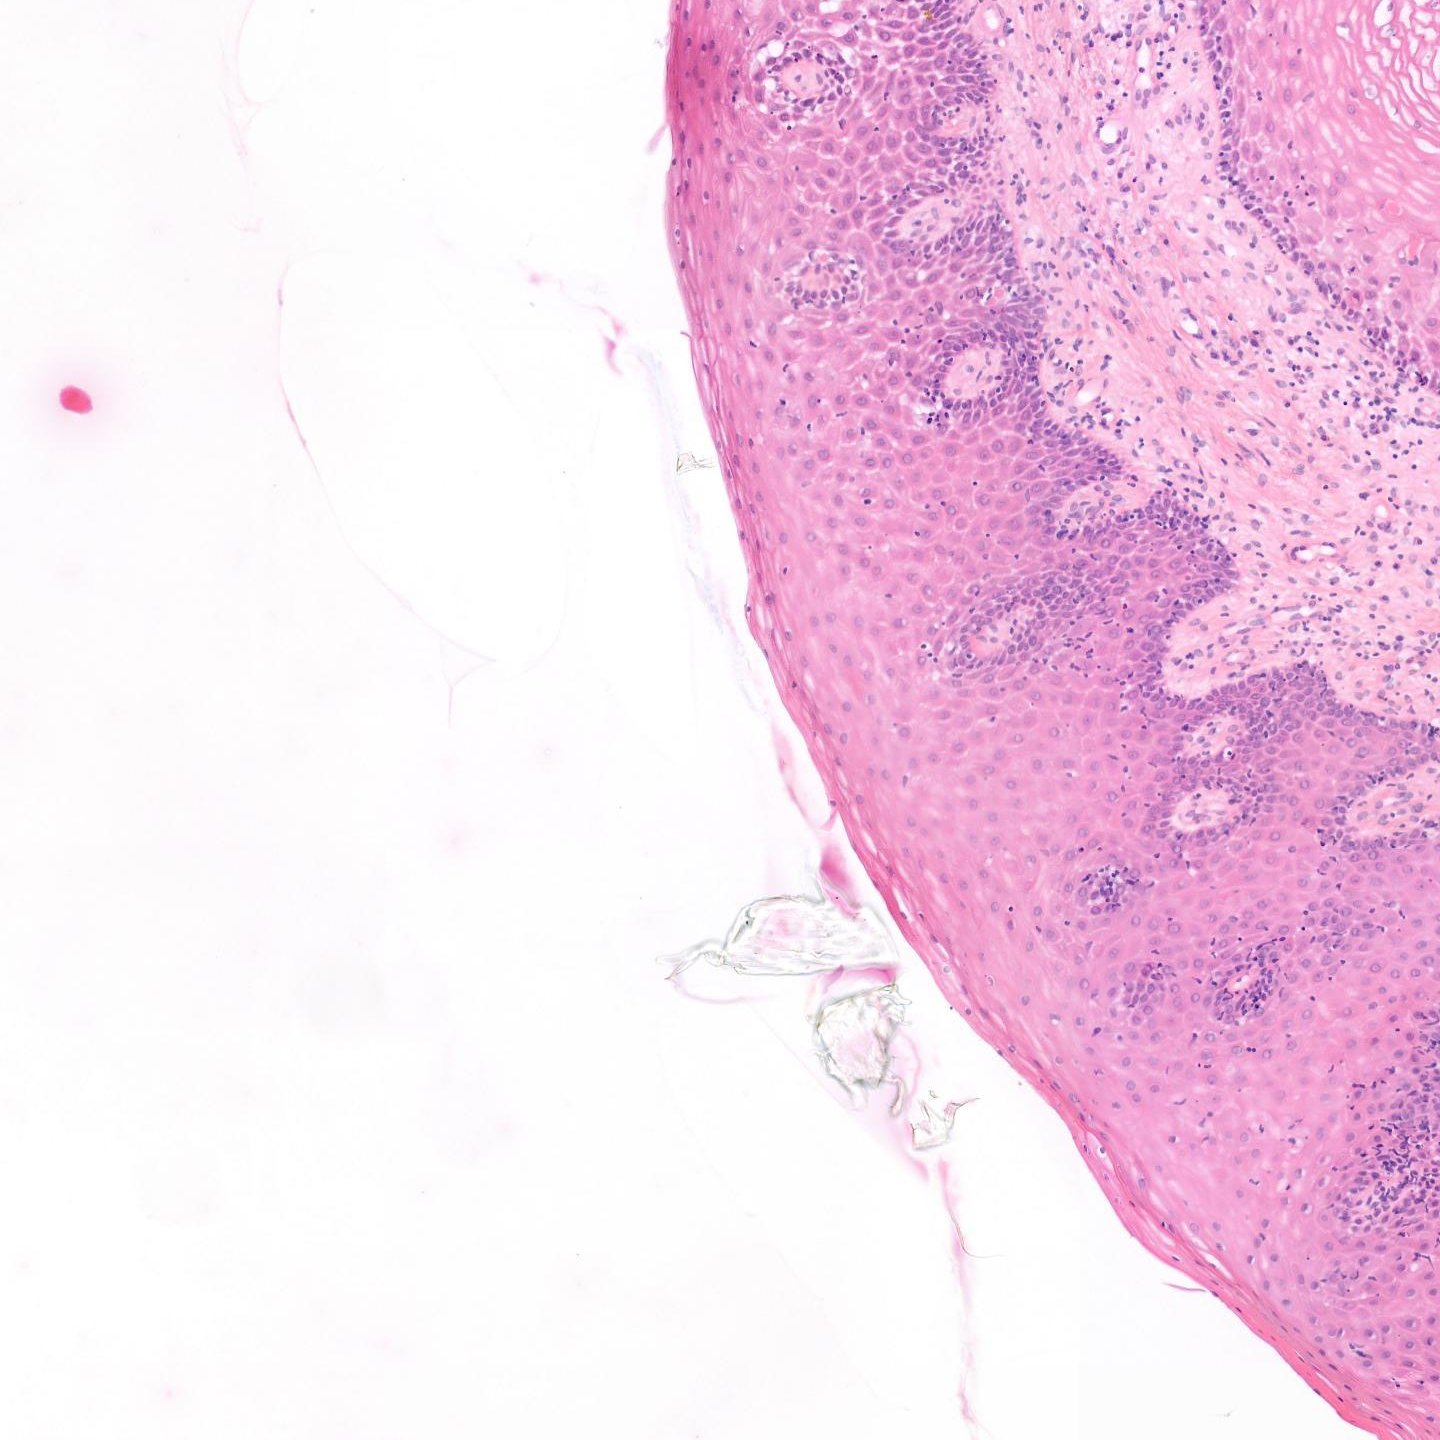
Biopsy of the uterine cervix.
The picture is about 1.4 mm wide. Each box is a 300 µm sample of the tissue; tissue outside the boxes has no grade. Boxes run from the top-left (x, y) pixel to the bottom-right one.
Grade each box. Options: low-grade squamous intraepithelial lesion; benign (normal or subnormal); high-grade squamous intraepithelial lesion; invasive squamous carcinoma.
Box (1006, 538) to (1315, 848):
Benign (normal or subnormal).